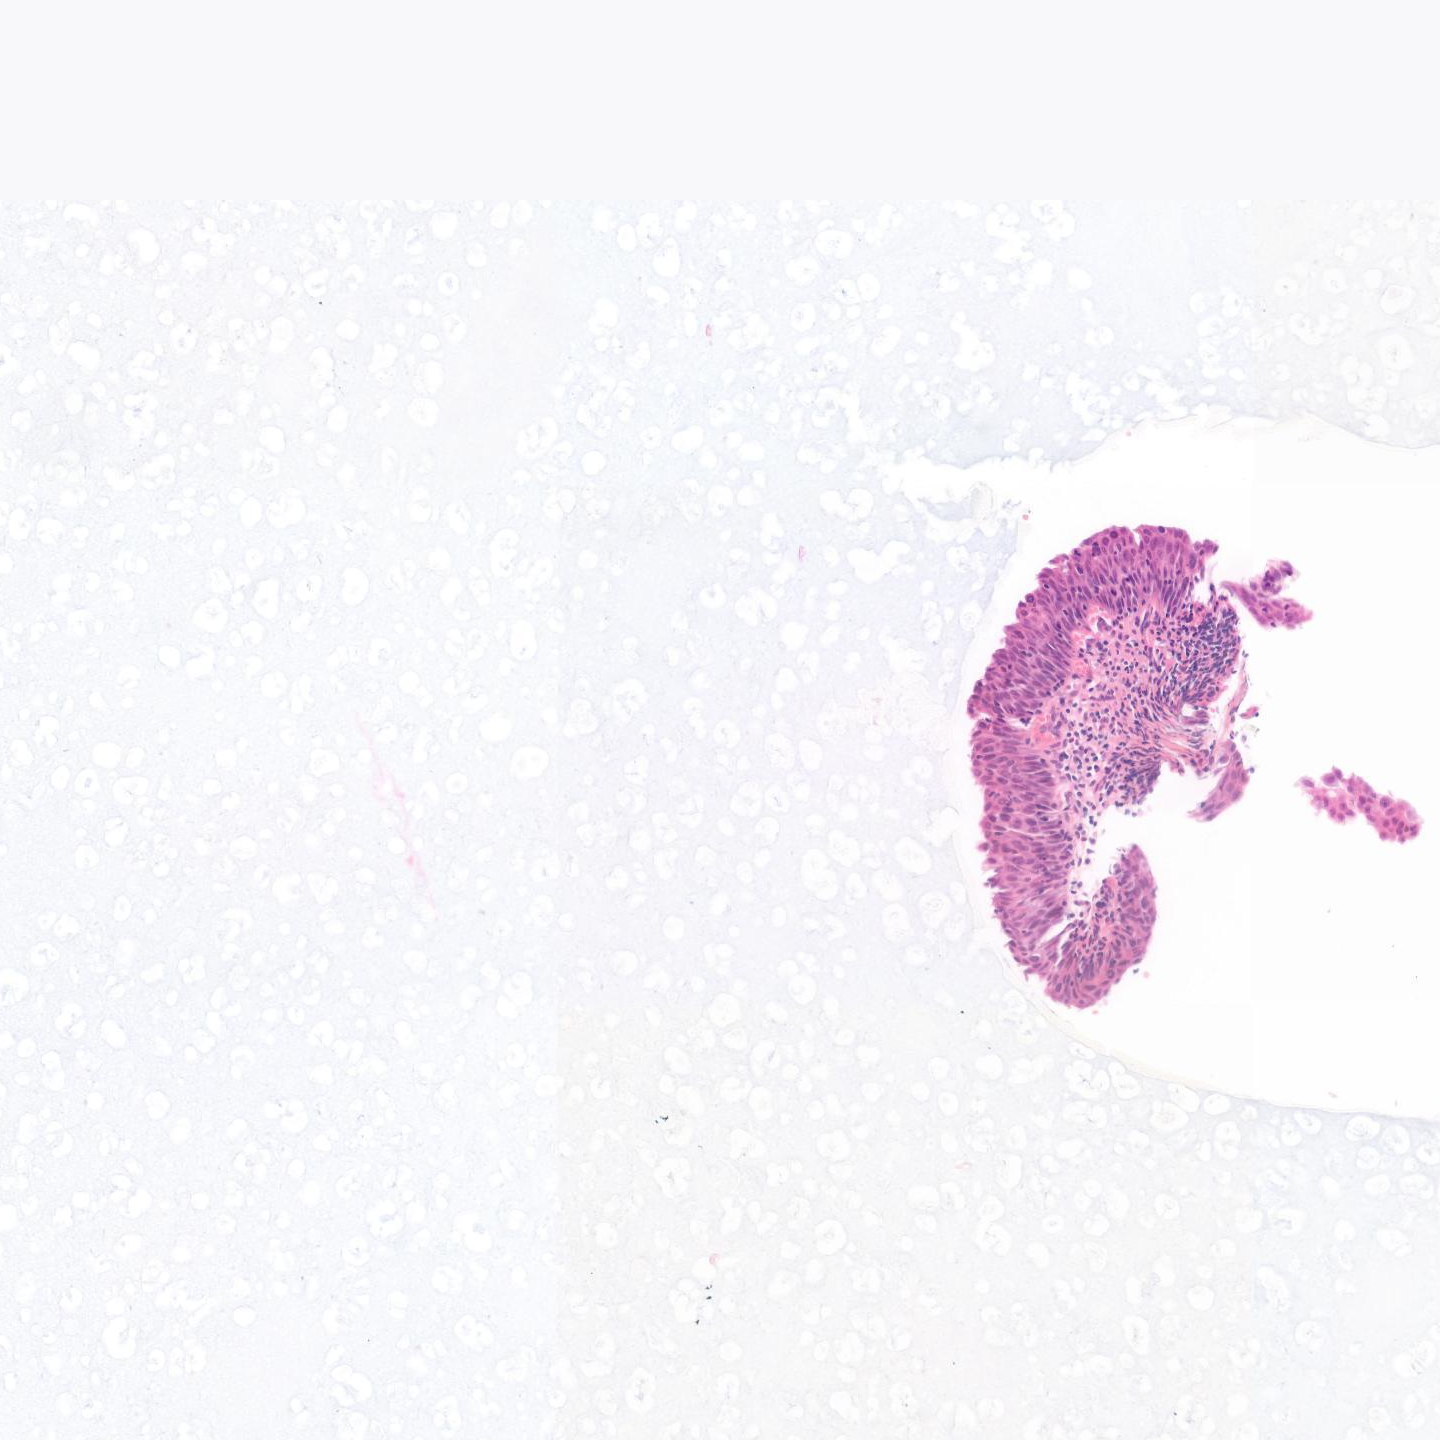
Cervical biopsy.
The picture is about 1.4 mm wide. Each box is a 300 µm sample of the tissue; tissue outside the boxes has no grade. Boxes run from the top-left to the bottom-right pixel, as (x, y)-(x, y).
HSIL (high-grade squamous intraepithelial lesion): (1015, 444)-(1325, 754); (920, 728)-(1229, 1037)